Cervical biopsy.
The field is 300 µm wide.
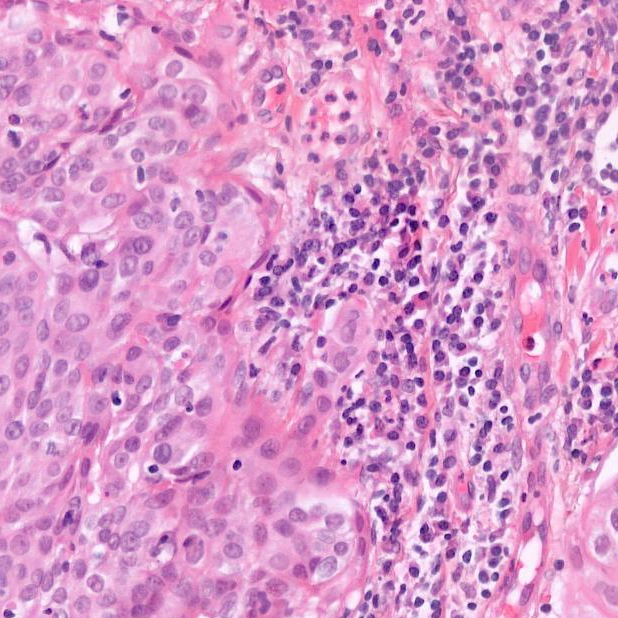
Invasive squamous carcinoma.